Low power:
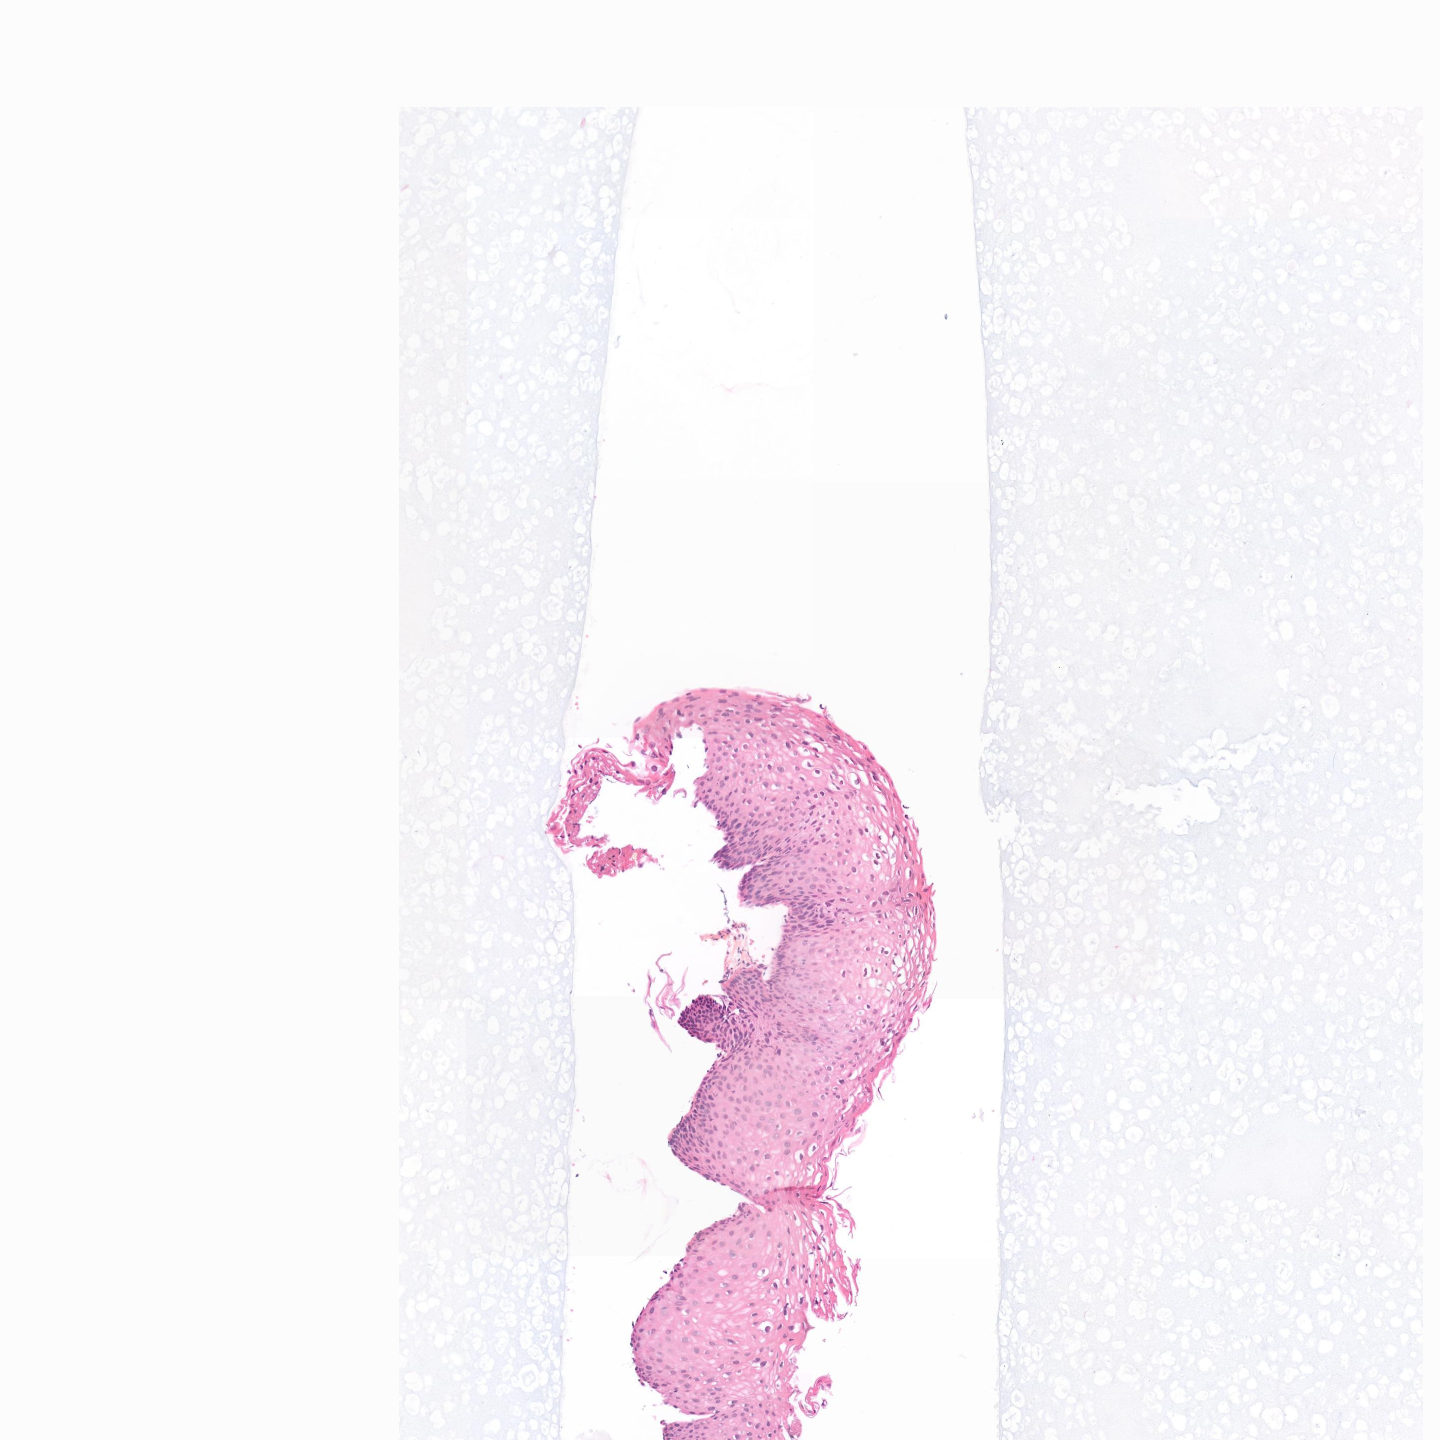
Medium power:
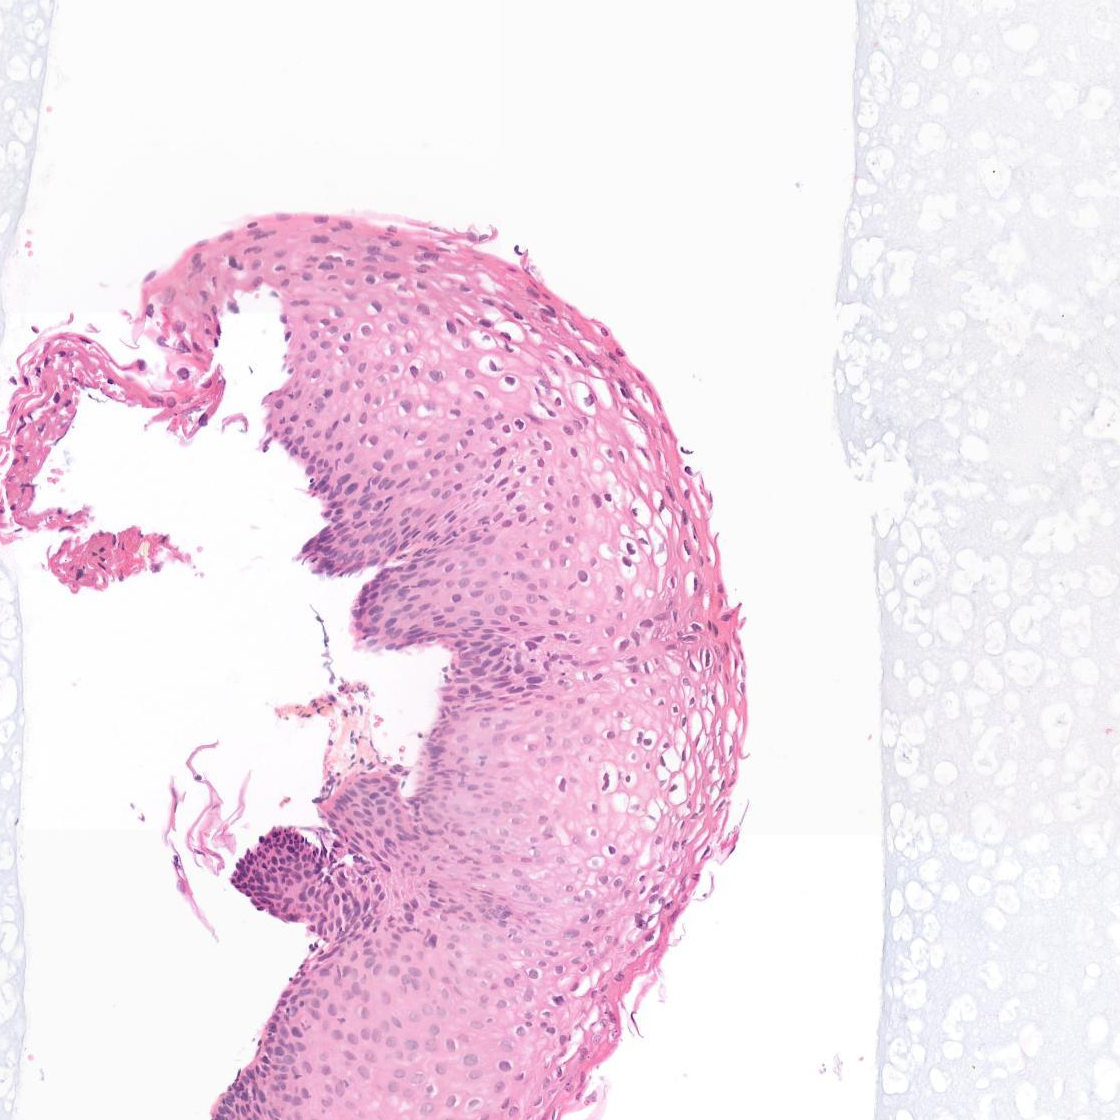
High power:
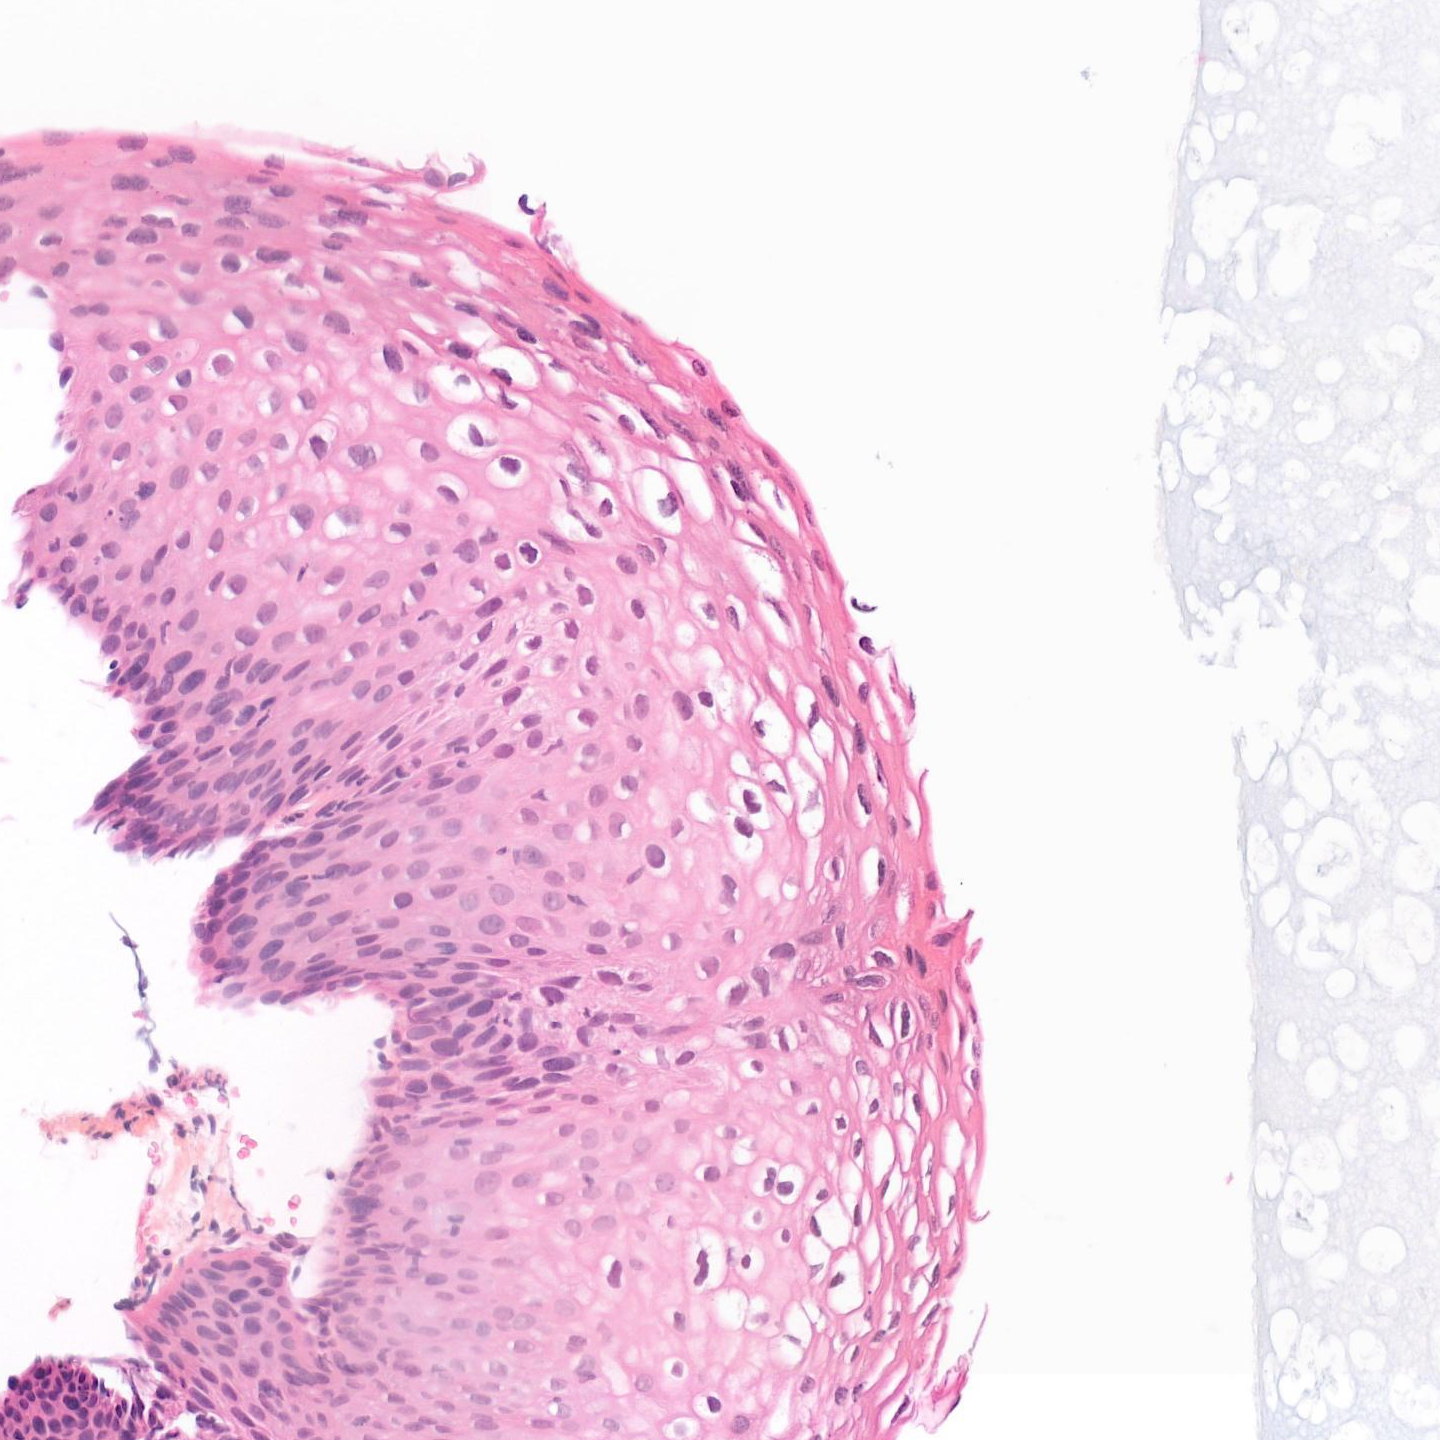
Biopsy of the uterine cervix.
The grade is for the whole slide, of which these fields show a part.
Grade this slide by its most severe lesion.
LSIL (low-grade squamous intraepithelial lesion).